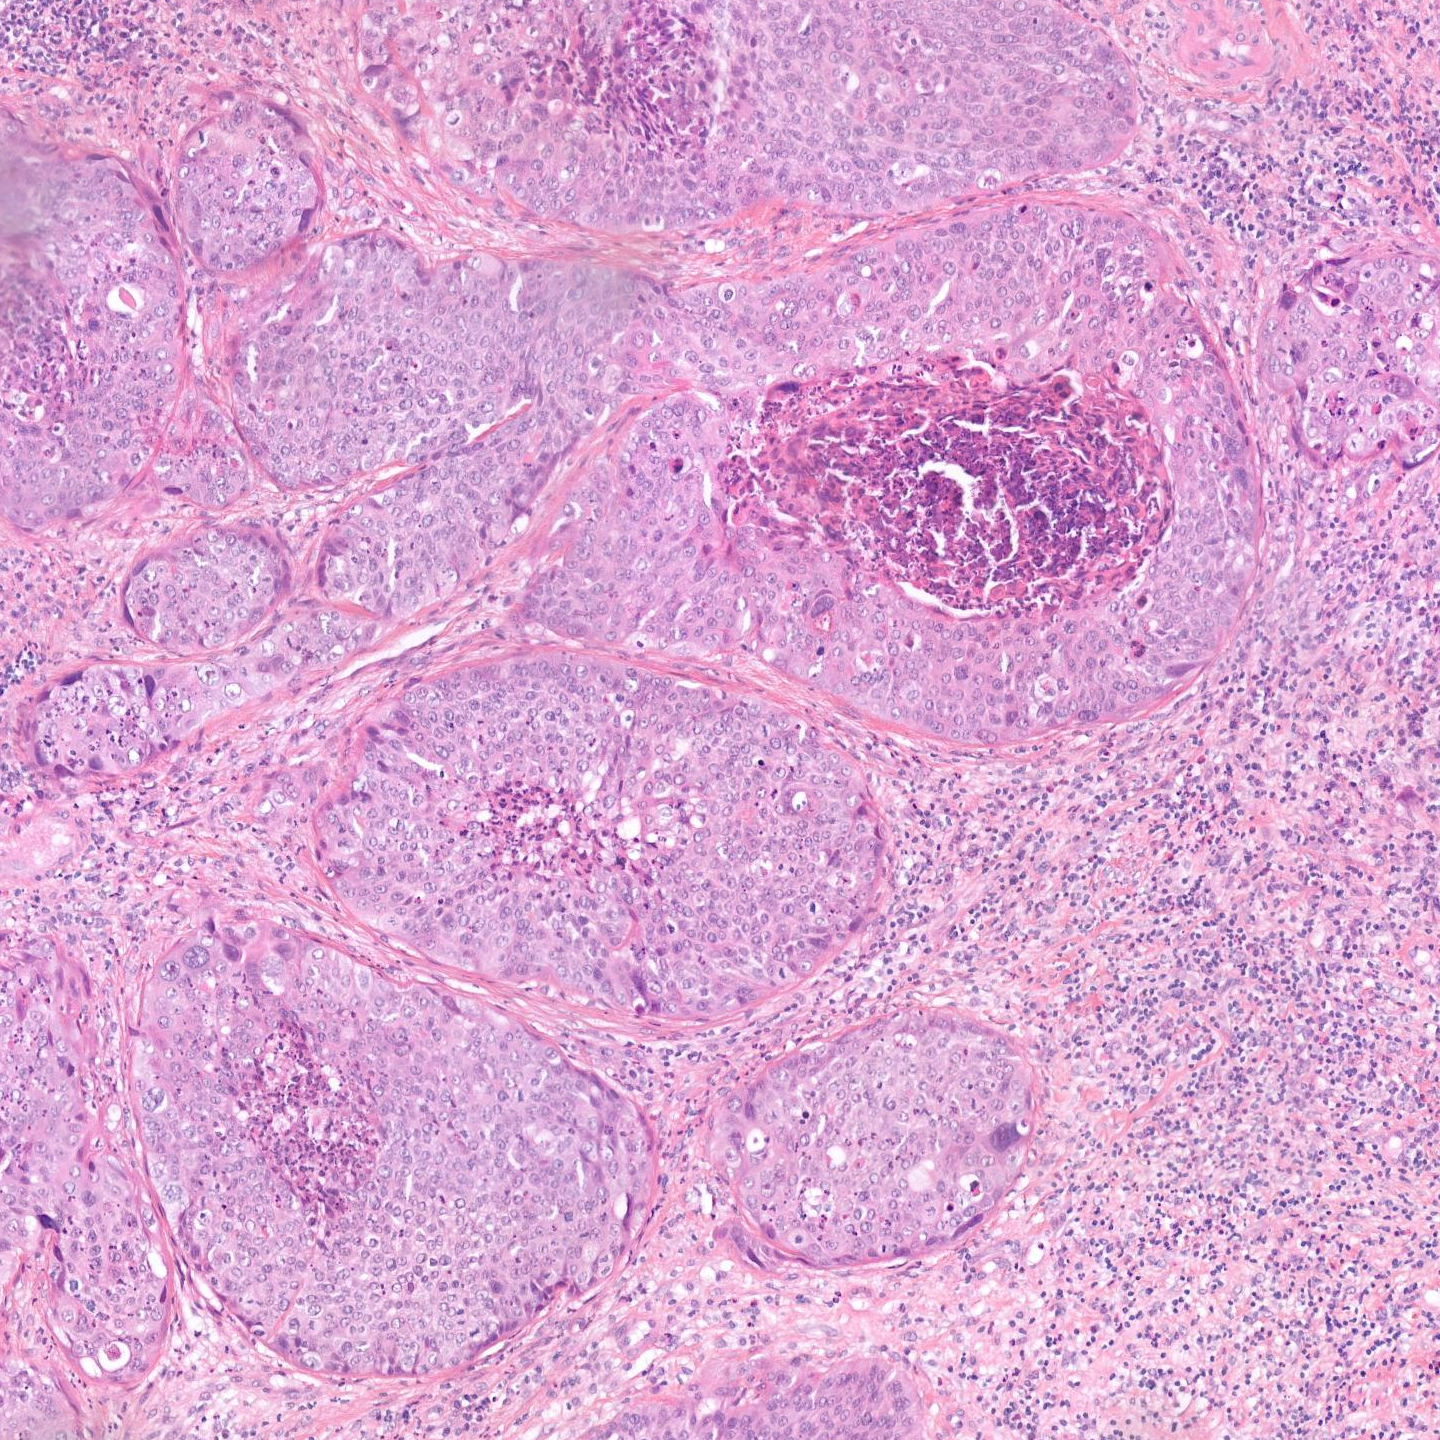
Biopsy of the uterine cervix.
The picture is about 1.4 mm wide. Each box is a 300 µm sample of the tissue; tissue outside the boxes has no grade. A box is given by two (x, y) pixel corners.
Invasive squamous carcinoma: (730, 593)-(1040, 902)